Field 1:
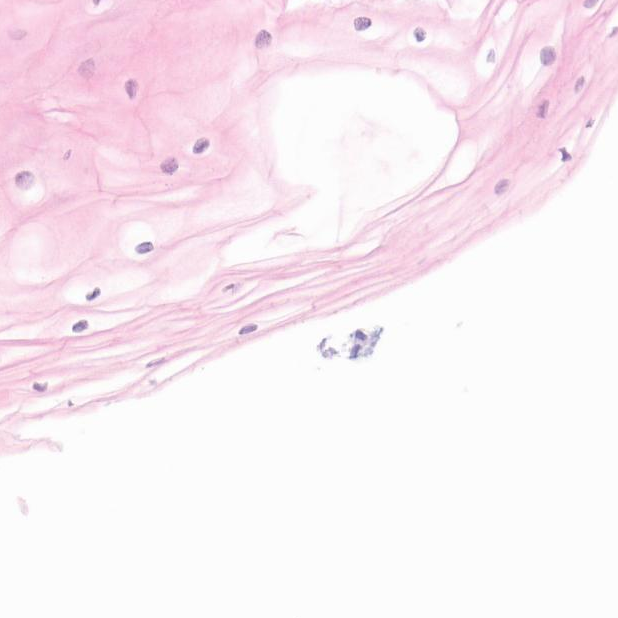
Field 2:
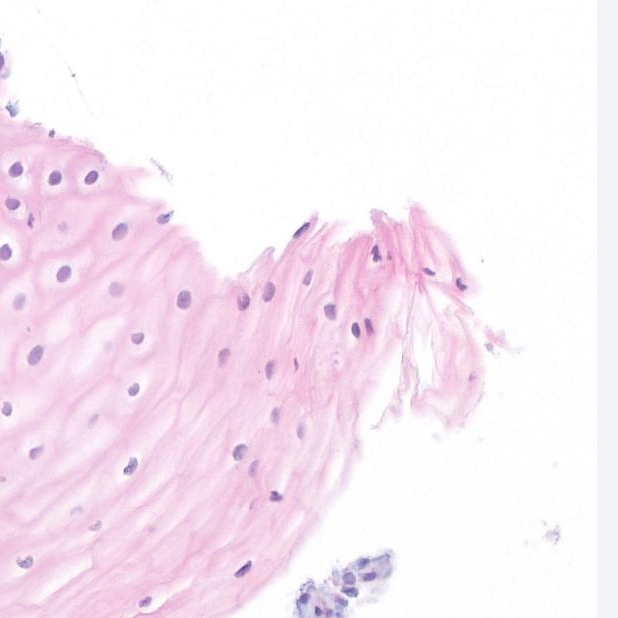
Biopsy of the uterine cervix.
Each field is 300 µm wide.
Field 1: benign (normal or subnormal).
Field 2: benign (normal or subnormal).